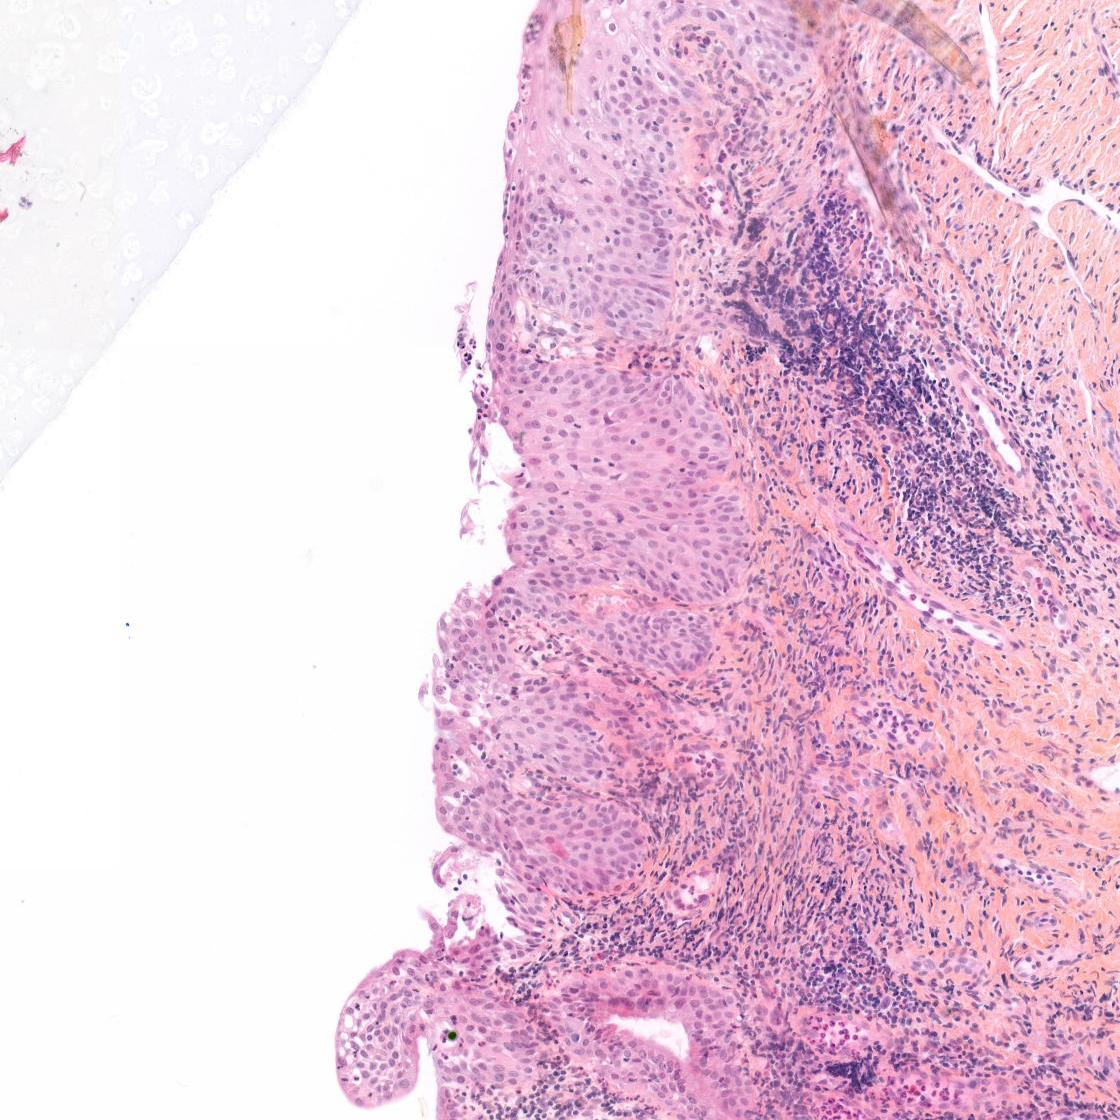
Biopsy of the uterine cervix.
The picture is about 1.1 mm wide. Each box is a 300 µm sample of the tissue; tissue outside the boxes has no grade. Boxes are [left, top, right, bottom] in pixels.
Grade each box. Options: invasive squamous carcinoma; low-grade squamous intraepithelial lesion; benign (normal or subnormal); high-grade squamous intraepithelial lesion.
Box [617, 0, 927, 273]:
Benign (normal or subnormal).
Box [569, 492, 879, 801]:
Benign (normal or subnormal).